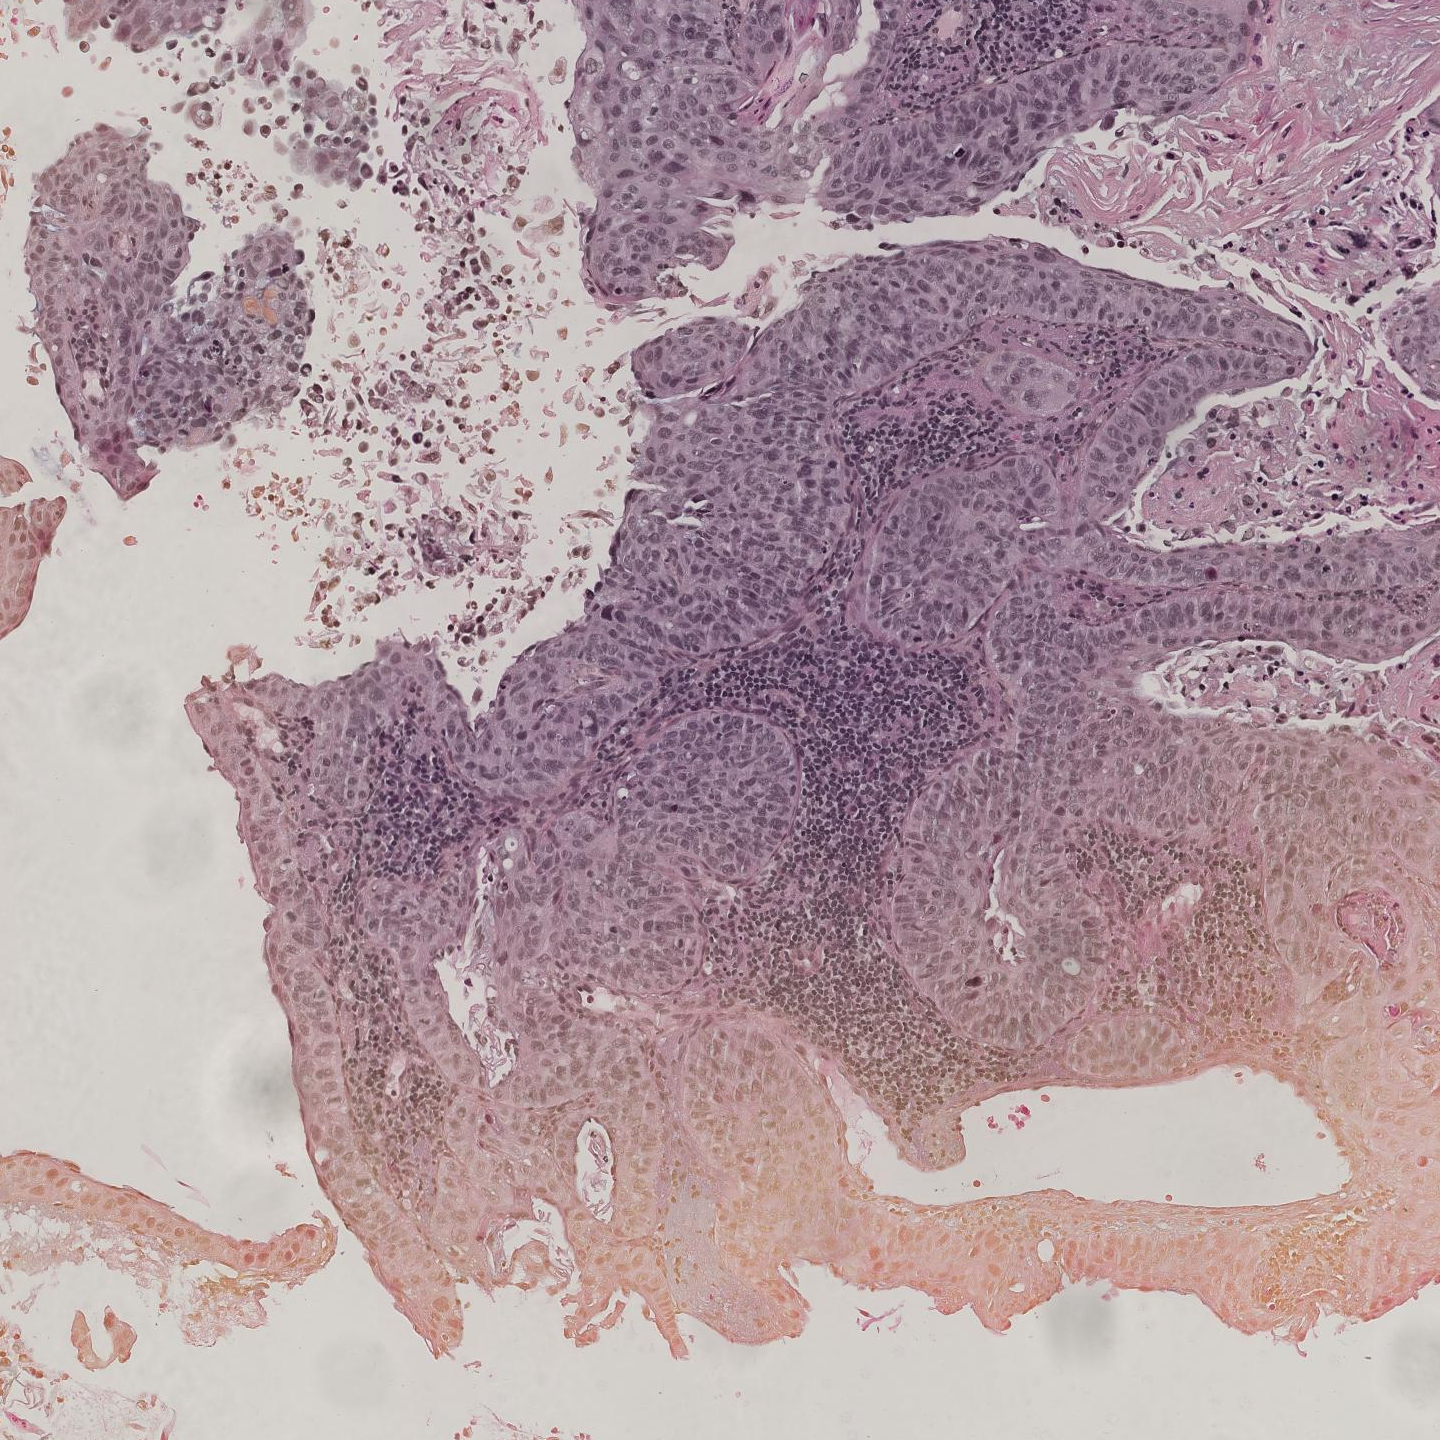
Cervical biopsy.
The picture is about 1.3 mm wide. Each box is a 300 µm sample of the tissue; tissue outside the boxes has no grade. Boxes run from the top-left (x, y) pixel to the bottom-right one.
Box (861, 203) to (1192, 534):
Invasive cancer (squamous carcinoma).
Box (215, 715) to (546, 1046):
Invasive cancer (squamous carcinoma).